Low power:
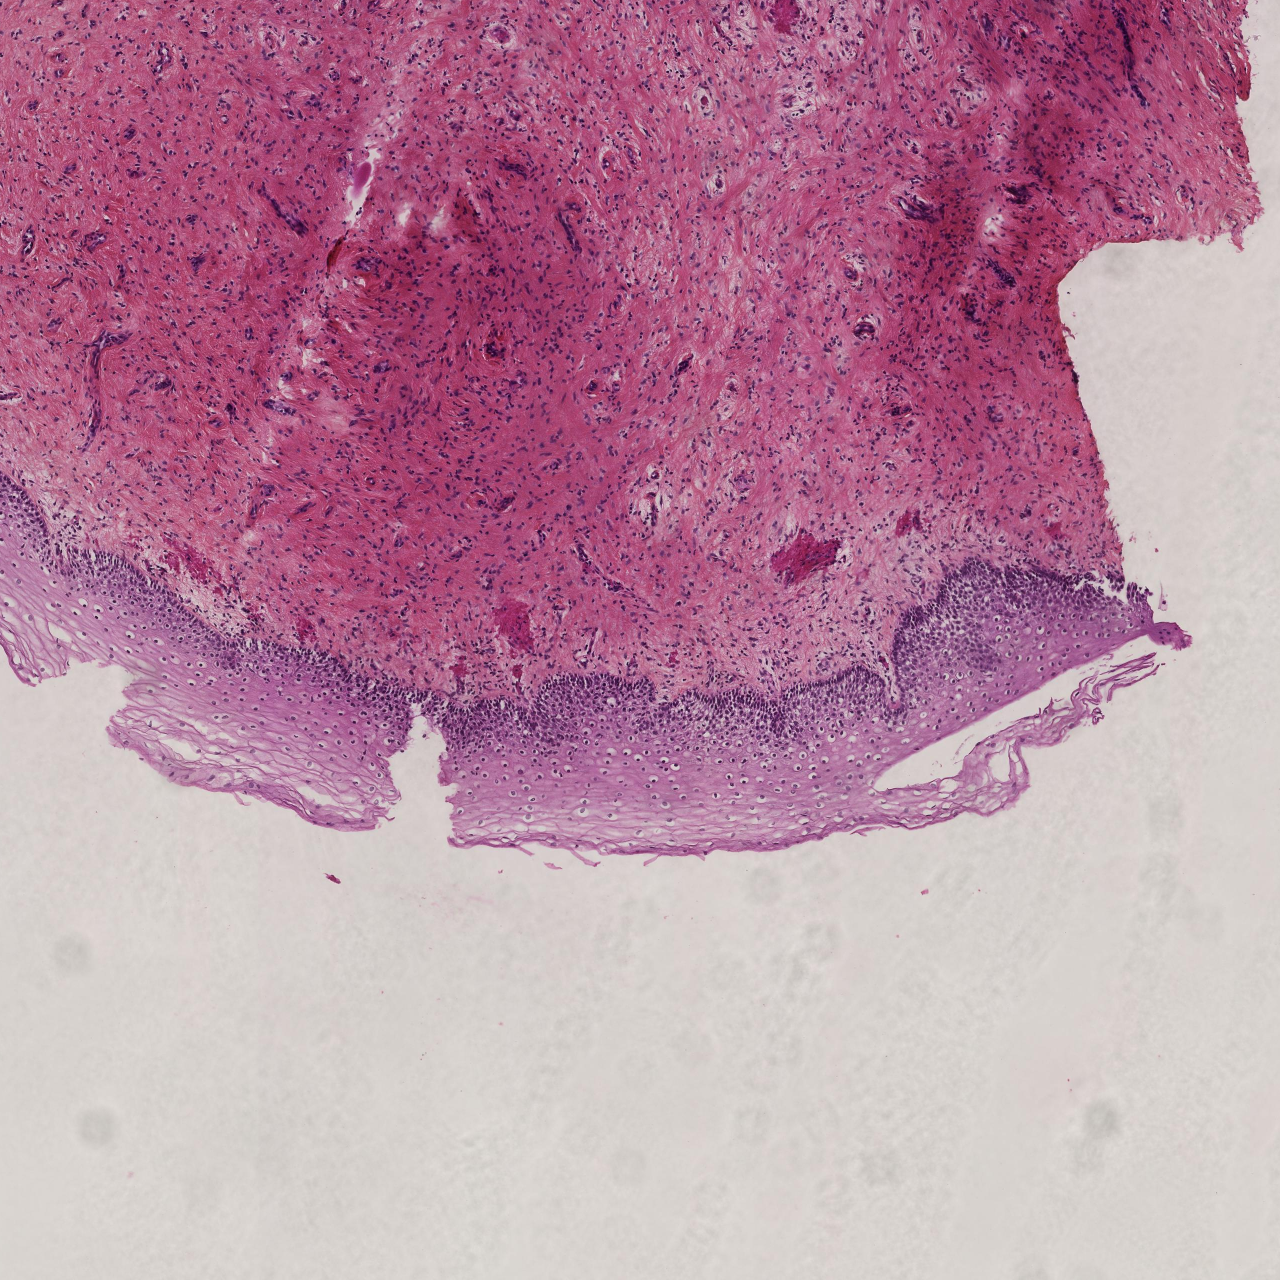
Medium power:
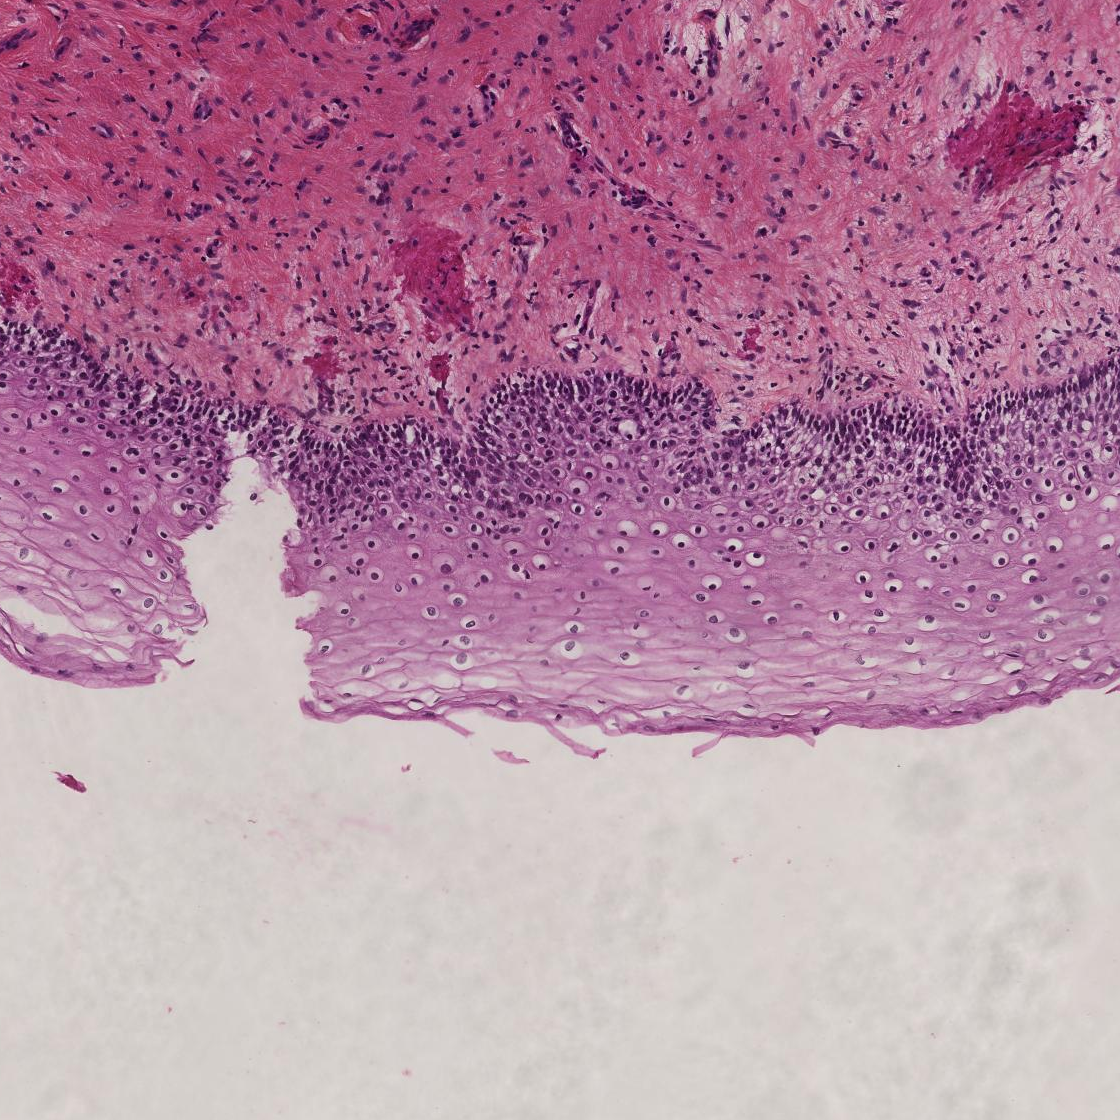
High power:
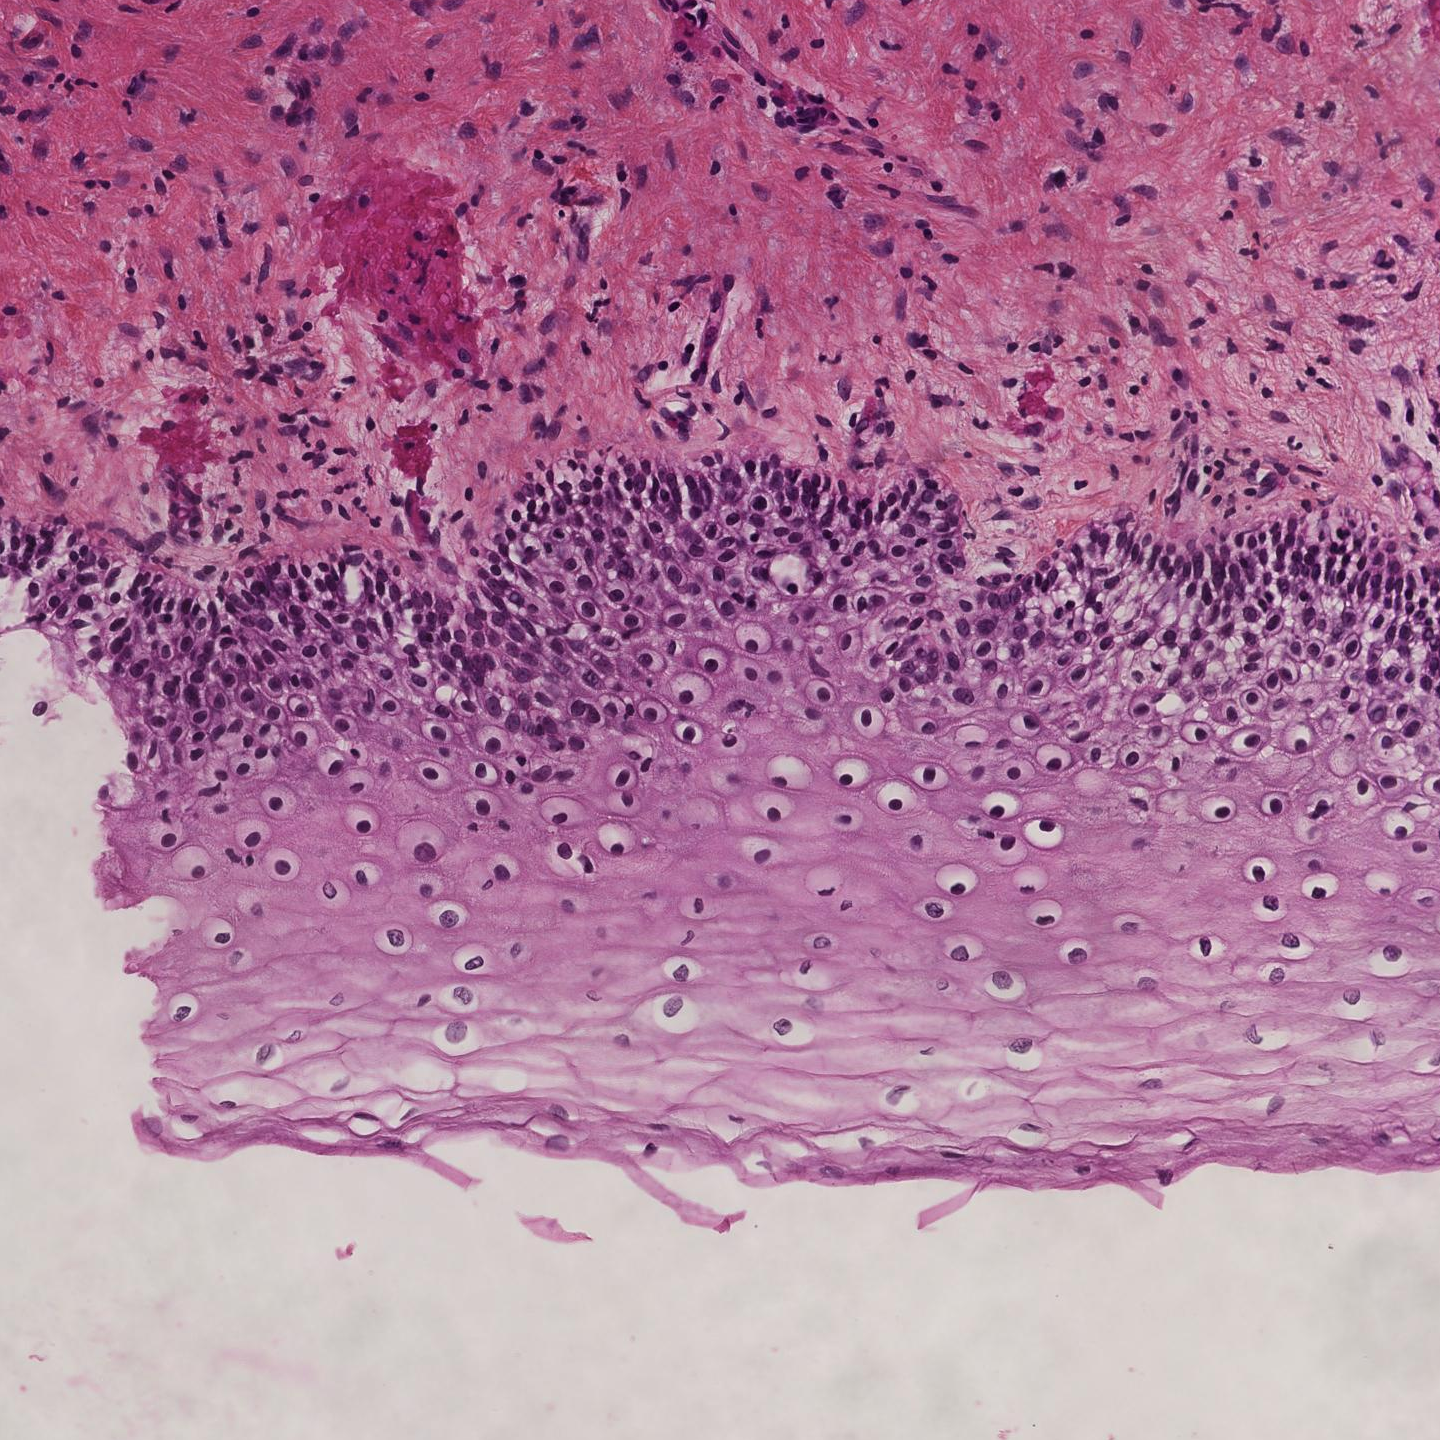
Cervical biopsy.
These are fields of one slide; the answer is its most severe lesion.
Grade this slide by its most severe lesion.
Most severe finding on the slide: benign.